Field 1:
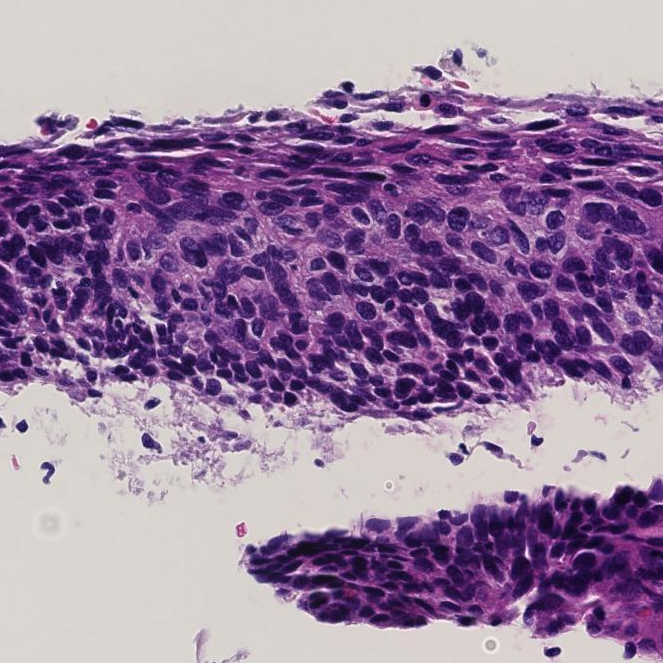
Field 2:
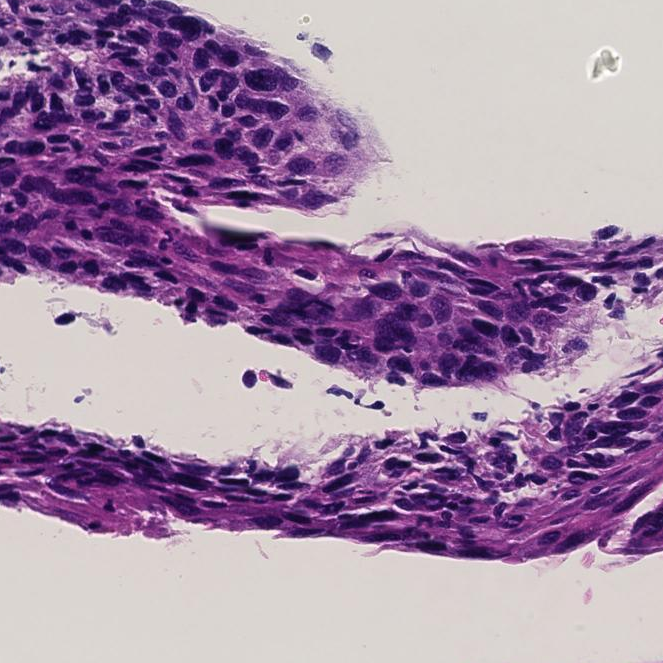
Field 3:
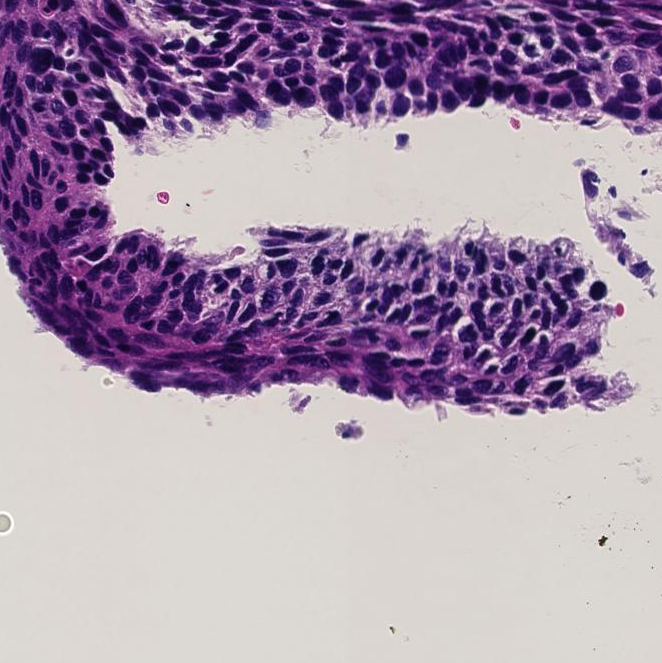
Cervical biopsy.
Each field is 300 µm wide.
Field 1: HSIL (high-grade squamous intraepithelial lesion).
Field 2: low-grade squamous intraepithelial lesion.
Field 3: HSIL (high-grade squamous intraepithelial lesion).